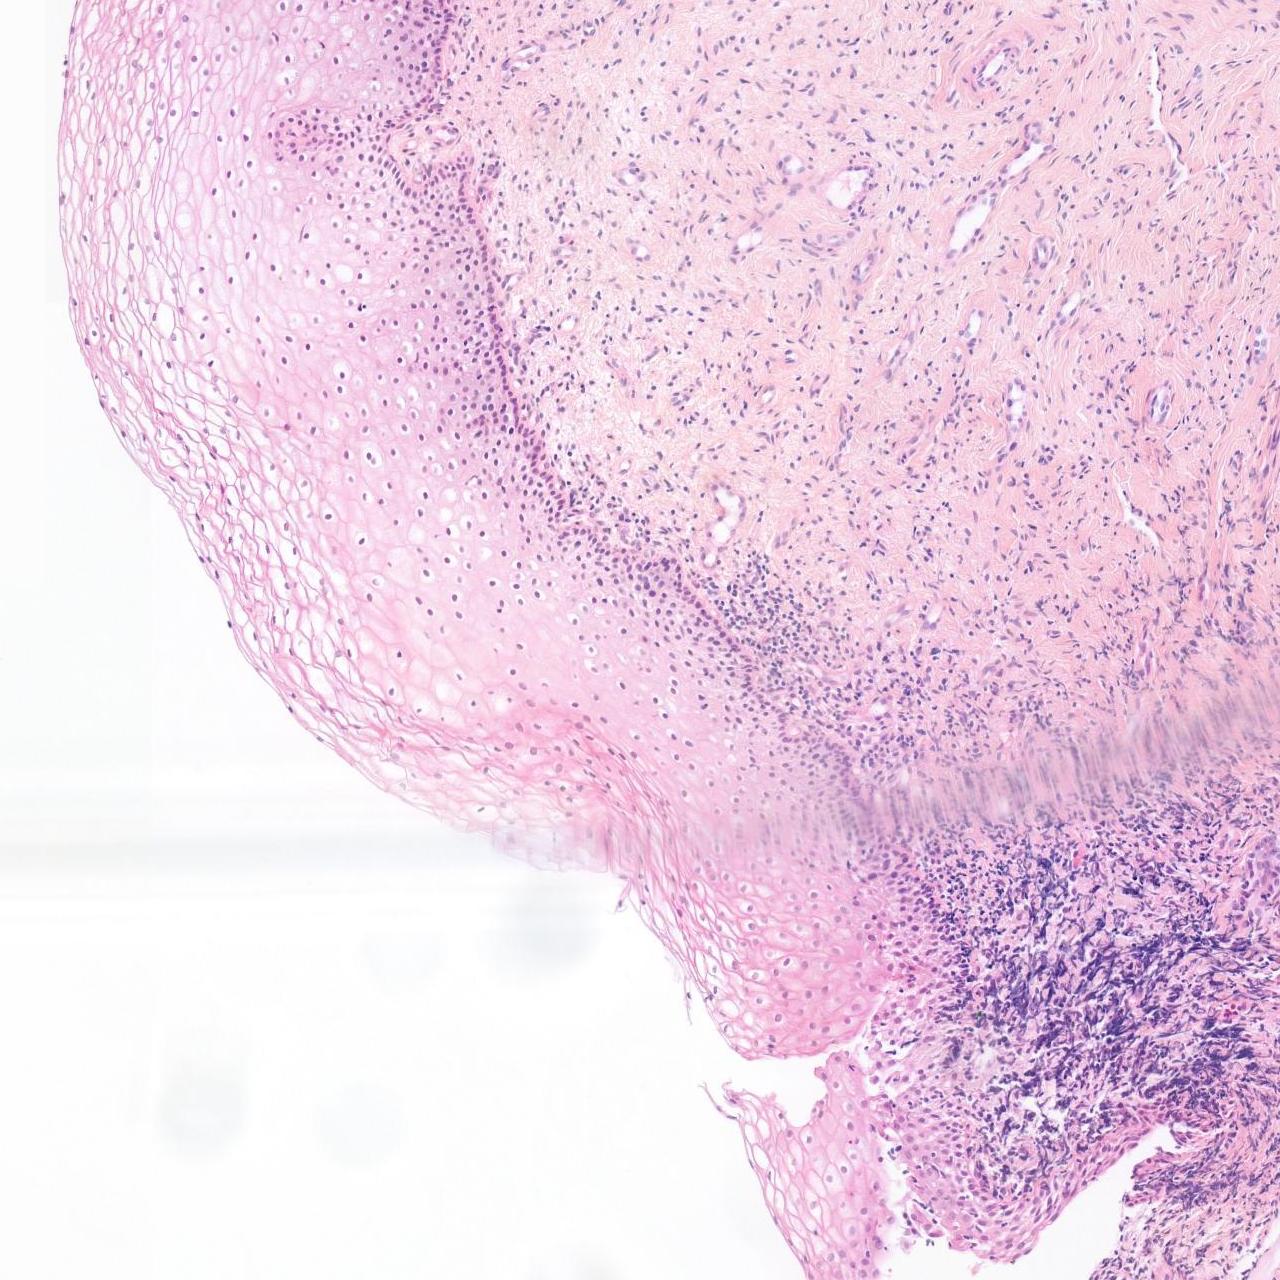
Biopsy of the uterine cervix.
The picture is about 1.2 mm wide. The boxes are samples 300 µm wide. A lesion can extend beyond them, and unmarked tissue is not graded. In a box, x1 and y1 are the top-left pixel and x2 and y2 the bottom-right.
Benign: x1=130 y1=161 x2=440 y2=470; x1=574 y1=653 x2=884 y2=962